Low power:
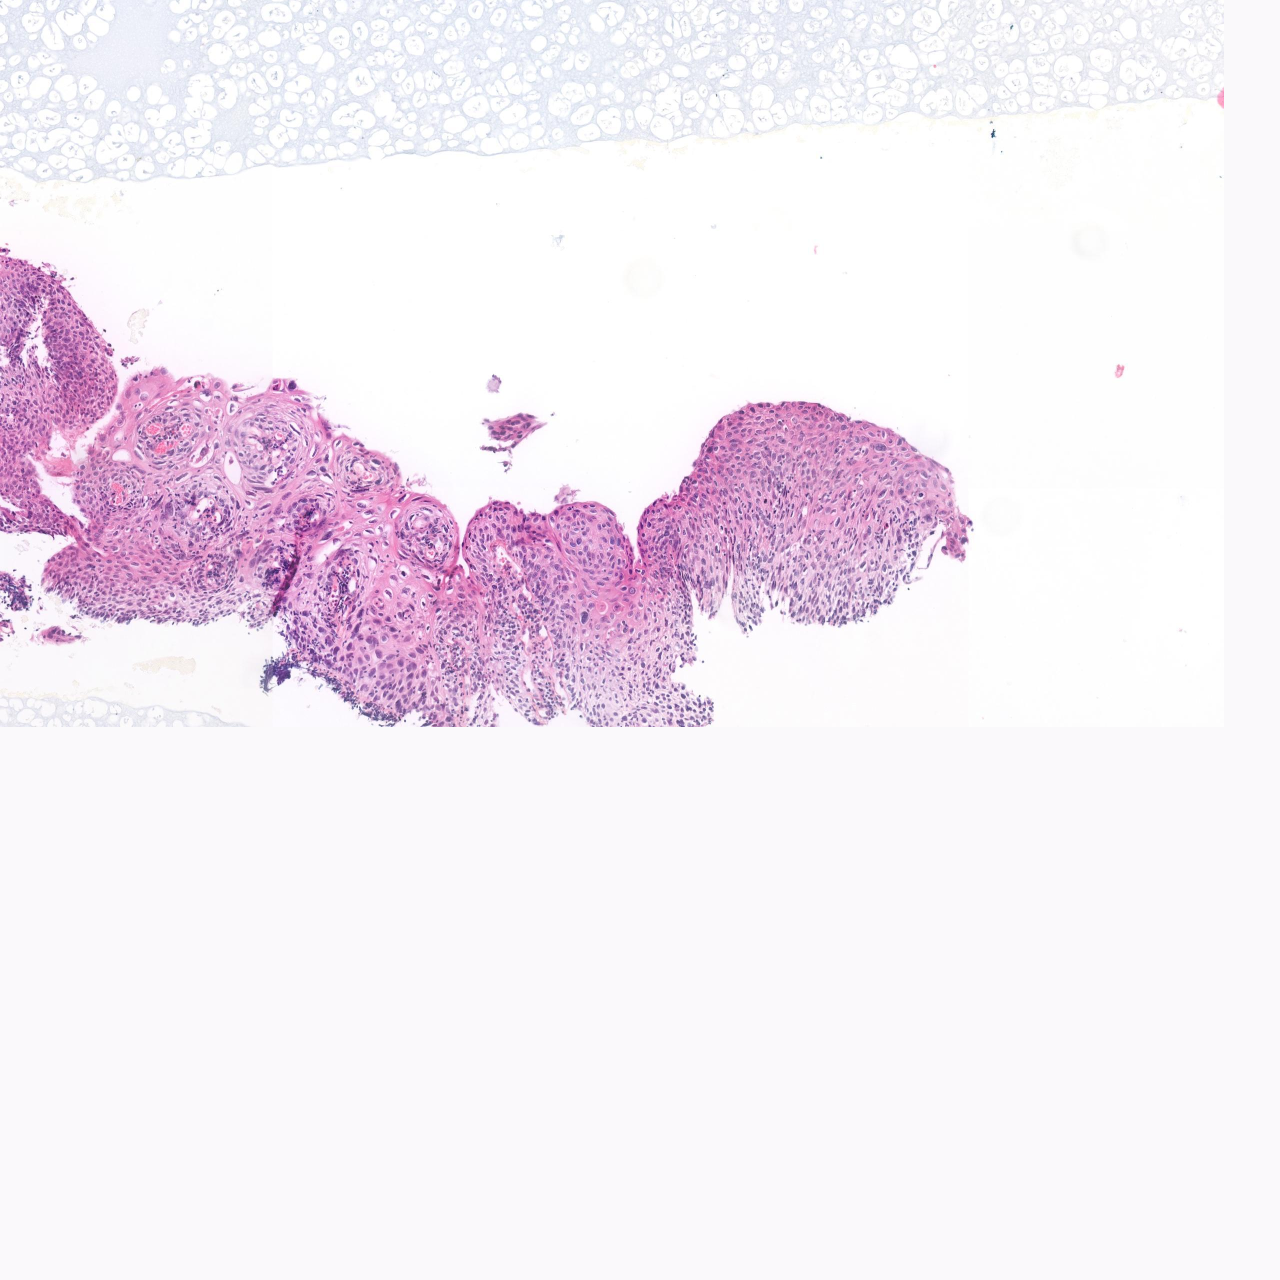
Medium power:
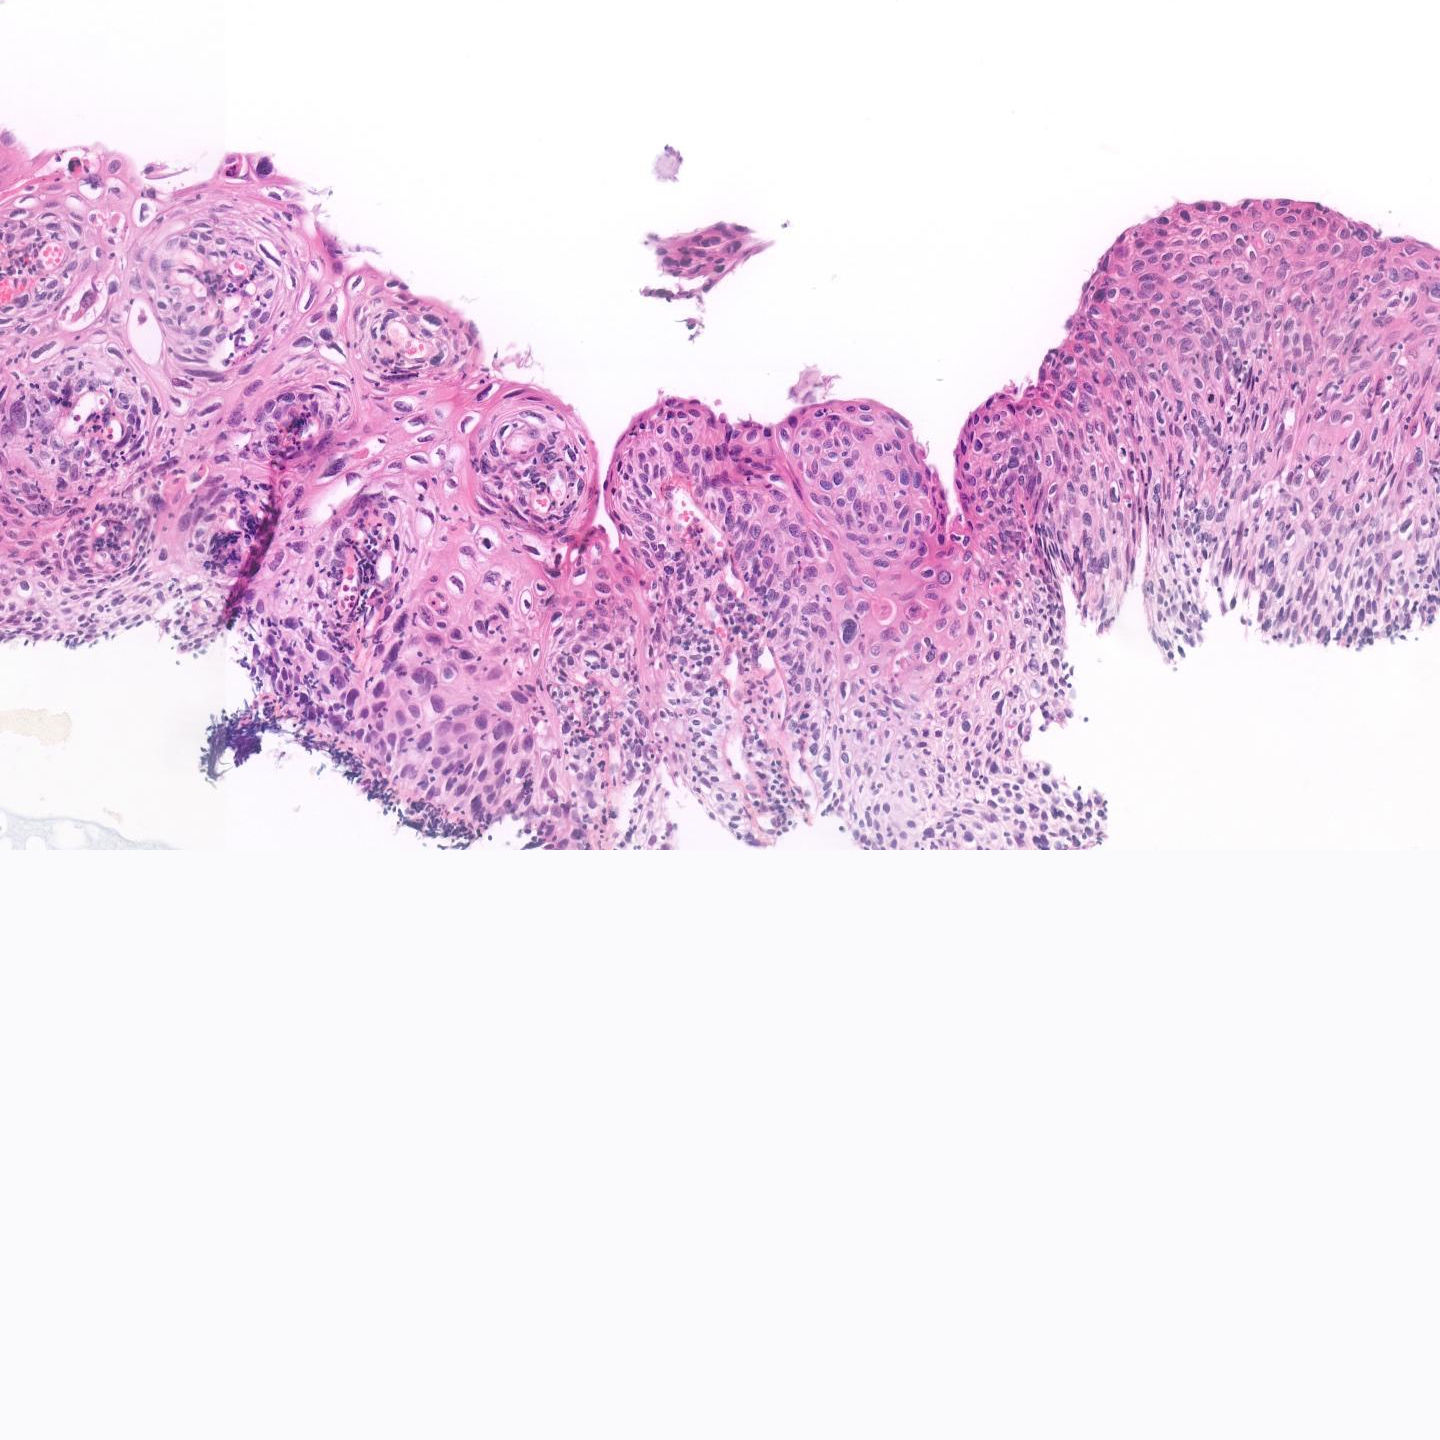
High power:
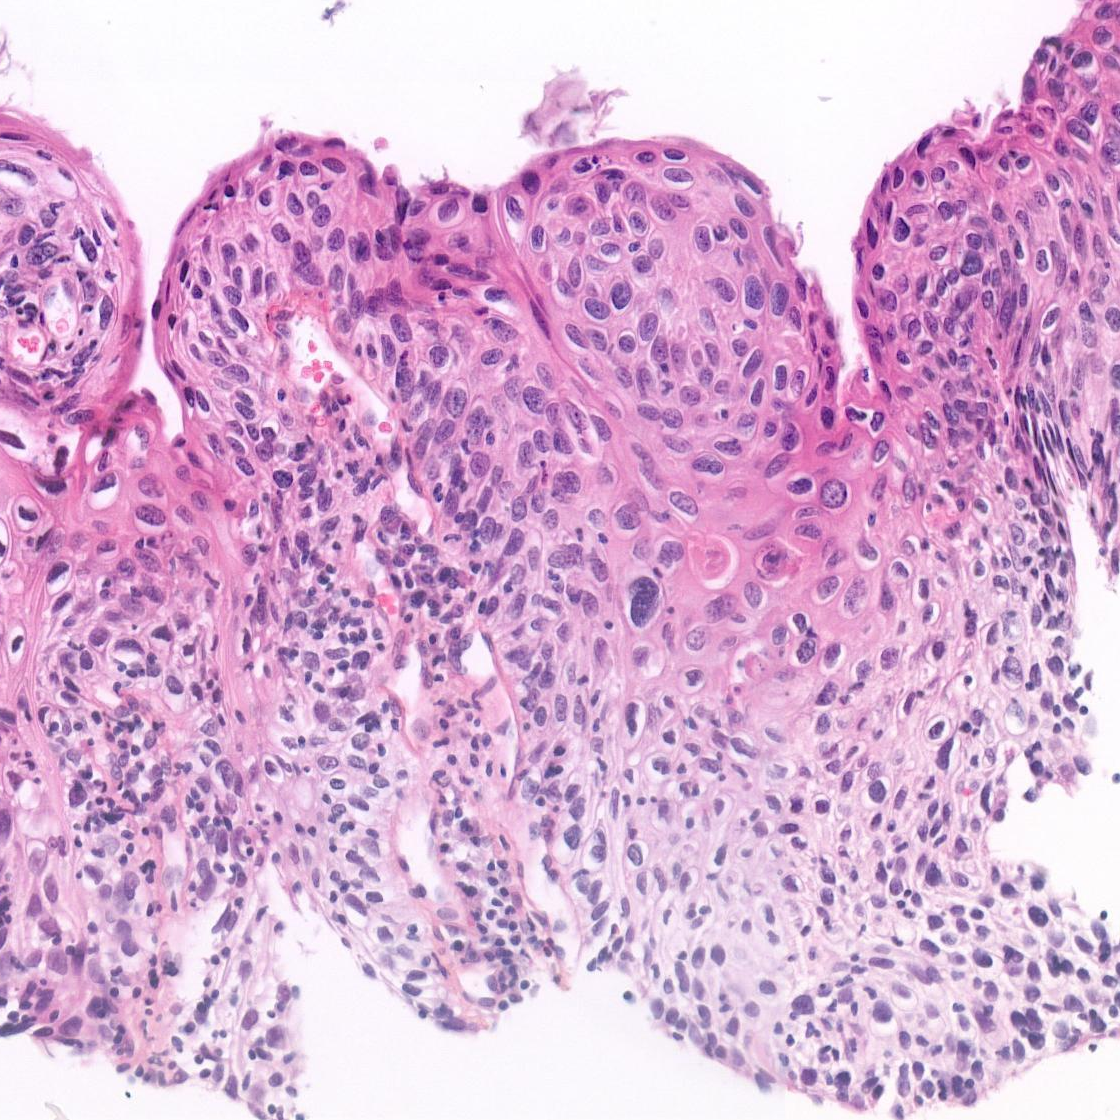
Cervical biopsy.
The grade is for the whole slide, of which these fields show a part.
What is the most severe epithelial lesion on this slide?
HSIL (high-grade squamous intraepithelial lesion).